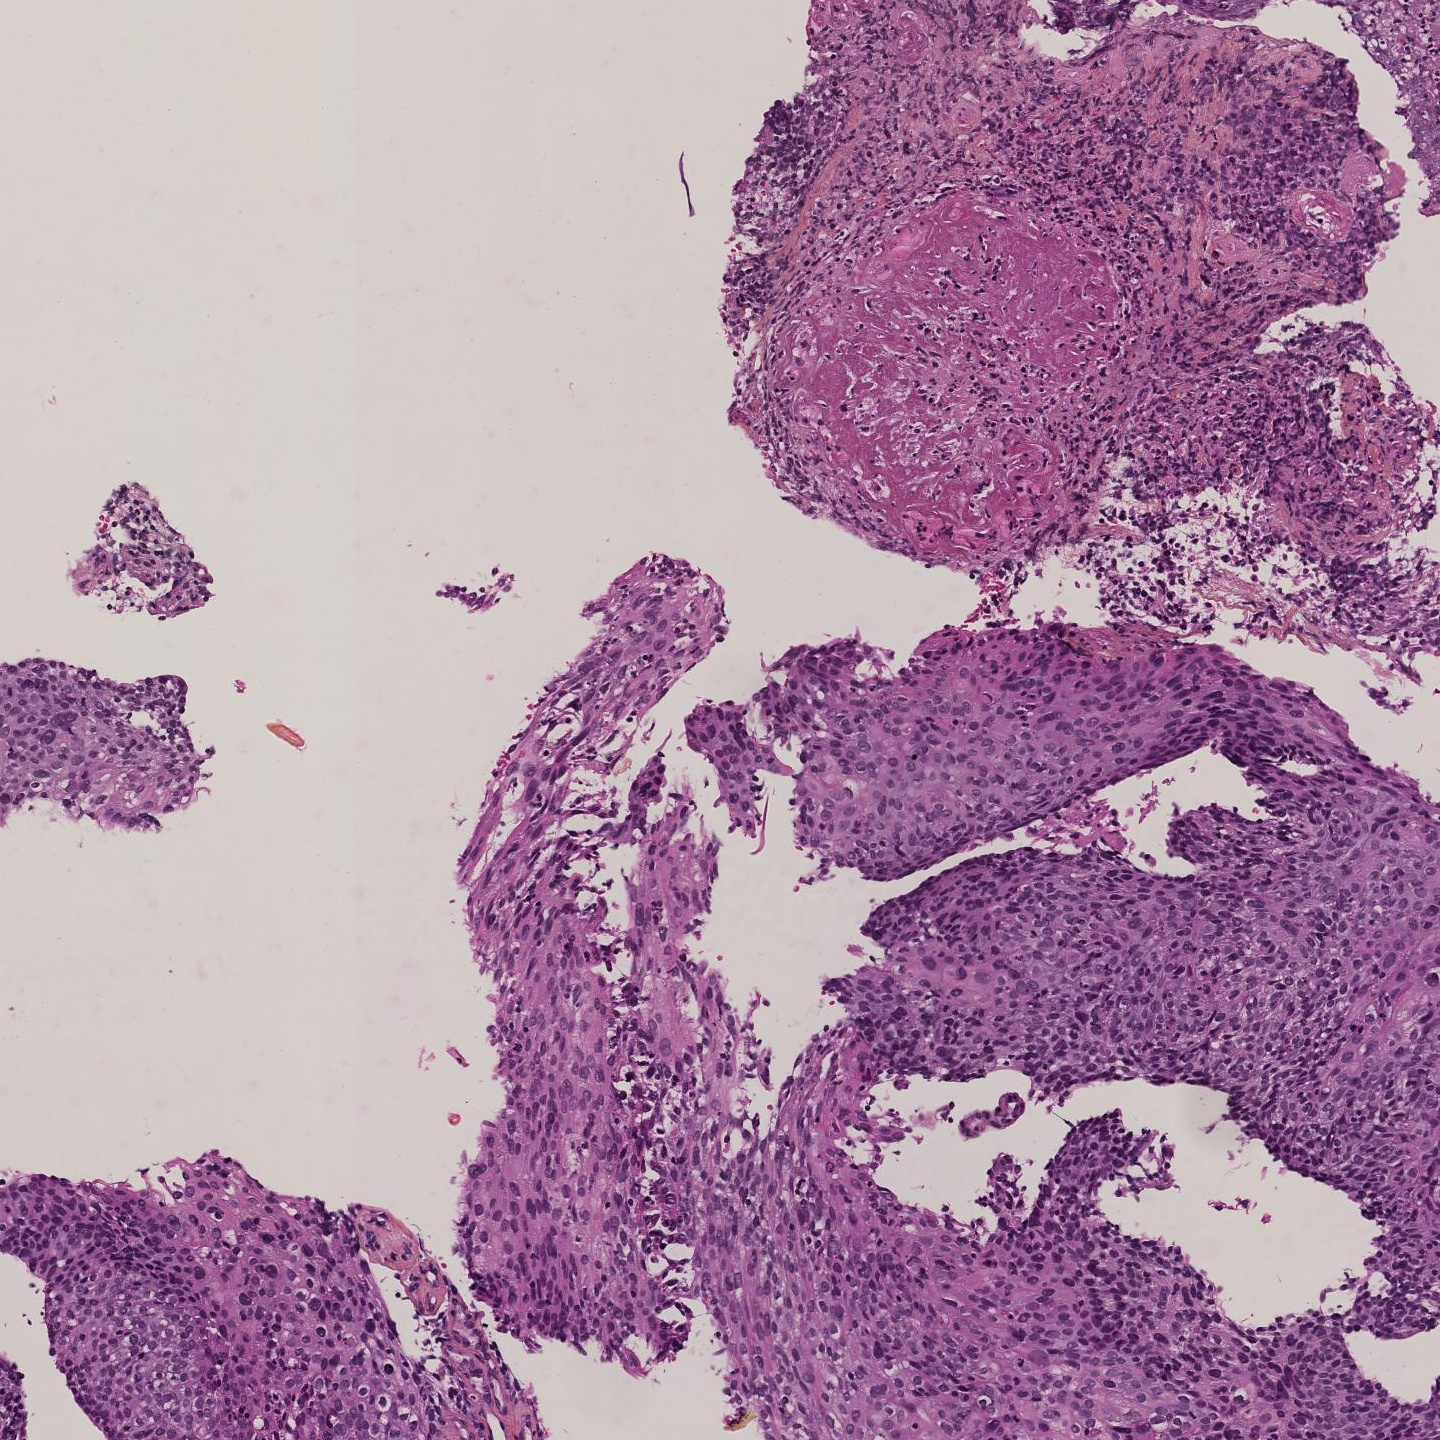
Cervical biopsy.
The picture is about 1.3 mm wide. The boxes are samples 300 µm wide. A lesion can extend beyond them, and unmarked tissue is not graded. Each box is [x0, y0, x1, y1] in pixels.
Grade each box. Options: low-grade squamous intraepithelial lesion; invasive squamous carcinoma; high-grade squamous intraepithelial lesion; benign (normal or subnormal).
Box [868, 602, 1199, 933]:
High-grade squamous intraepithelial lesion.